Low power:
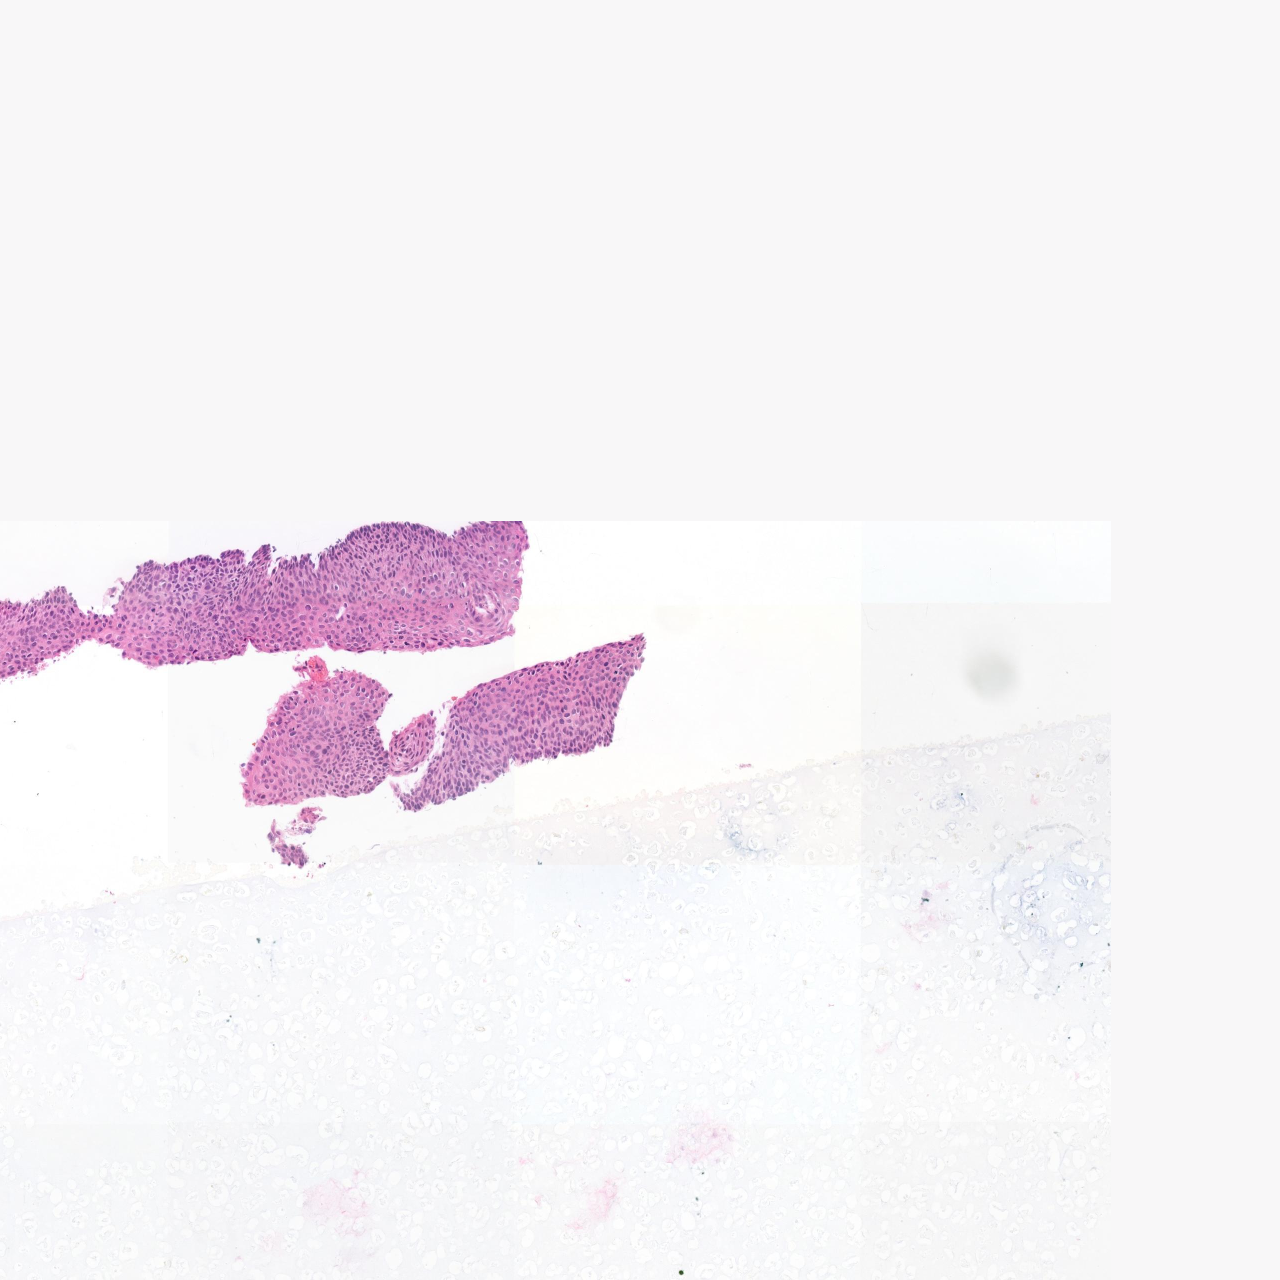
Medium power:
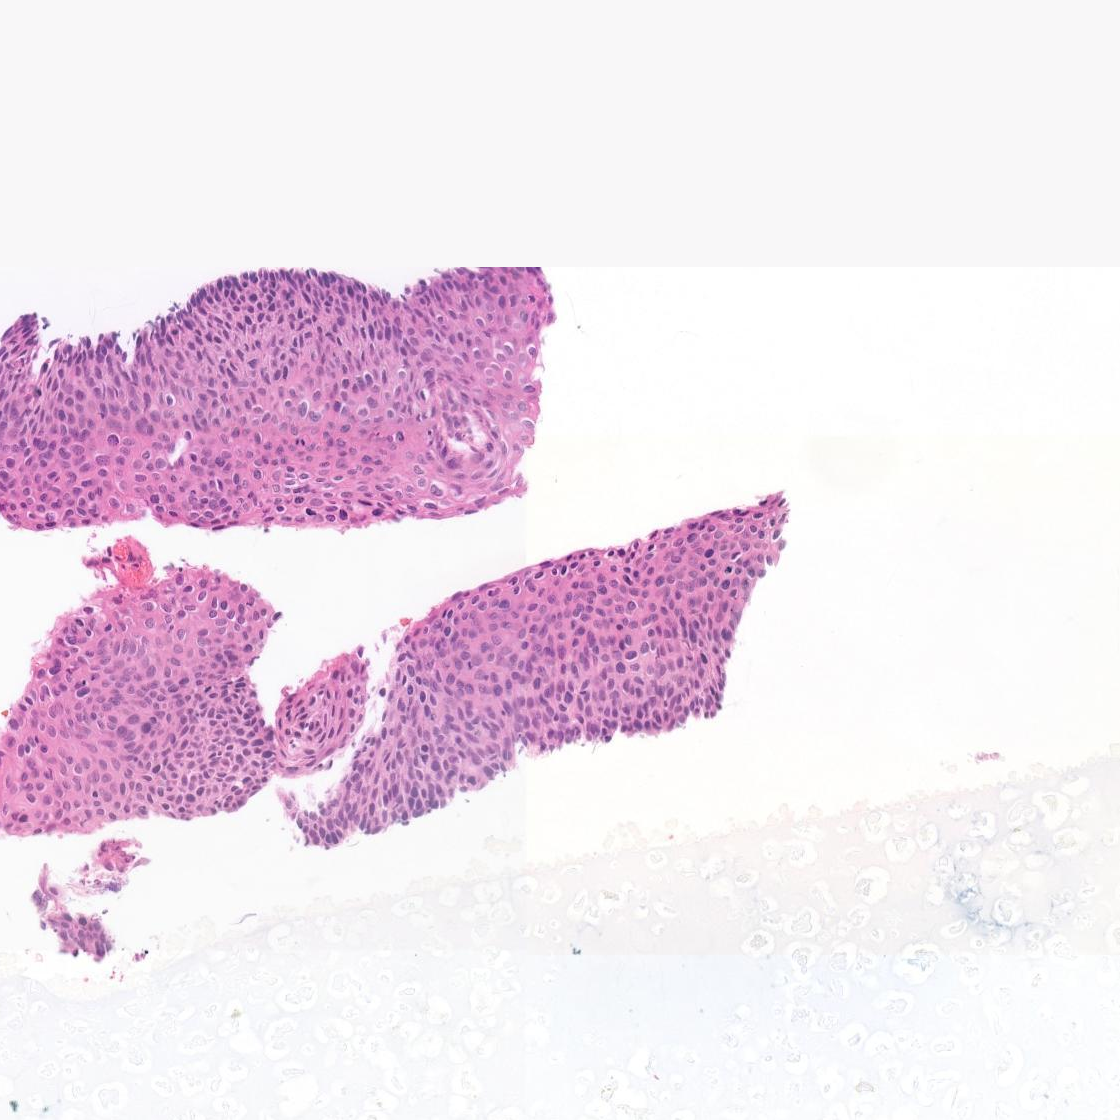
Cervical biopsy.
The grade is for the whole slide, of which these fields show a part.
Most severe finding on the slide: high-grade squamous intraepithelial lesion.